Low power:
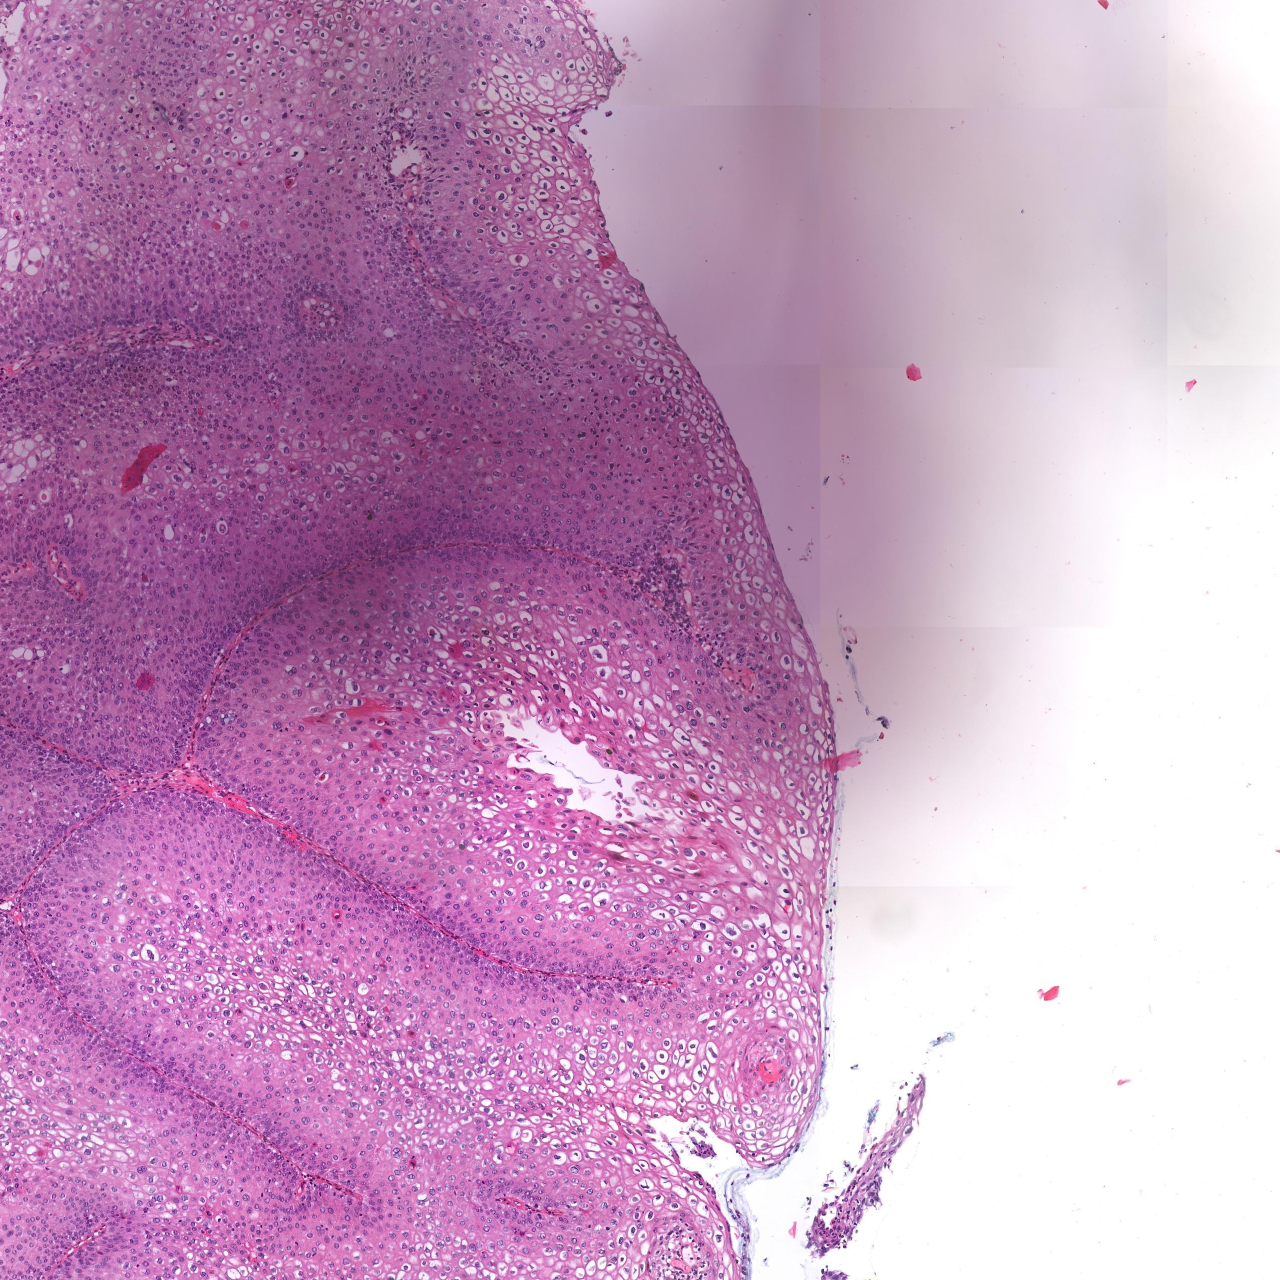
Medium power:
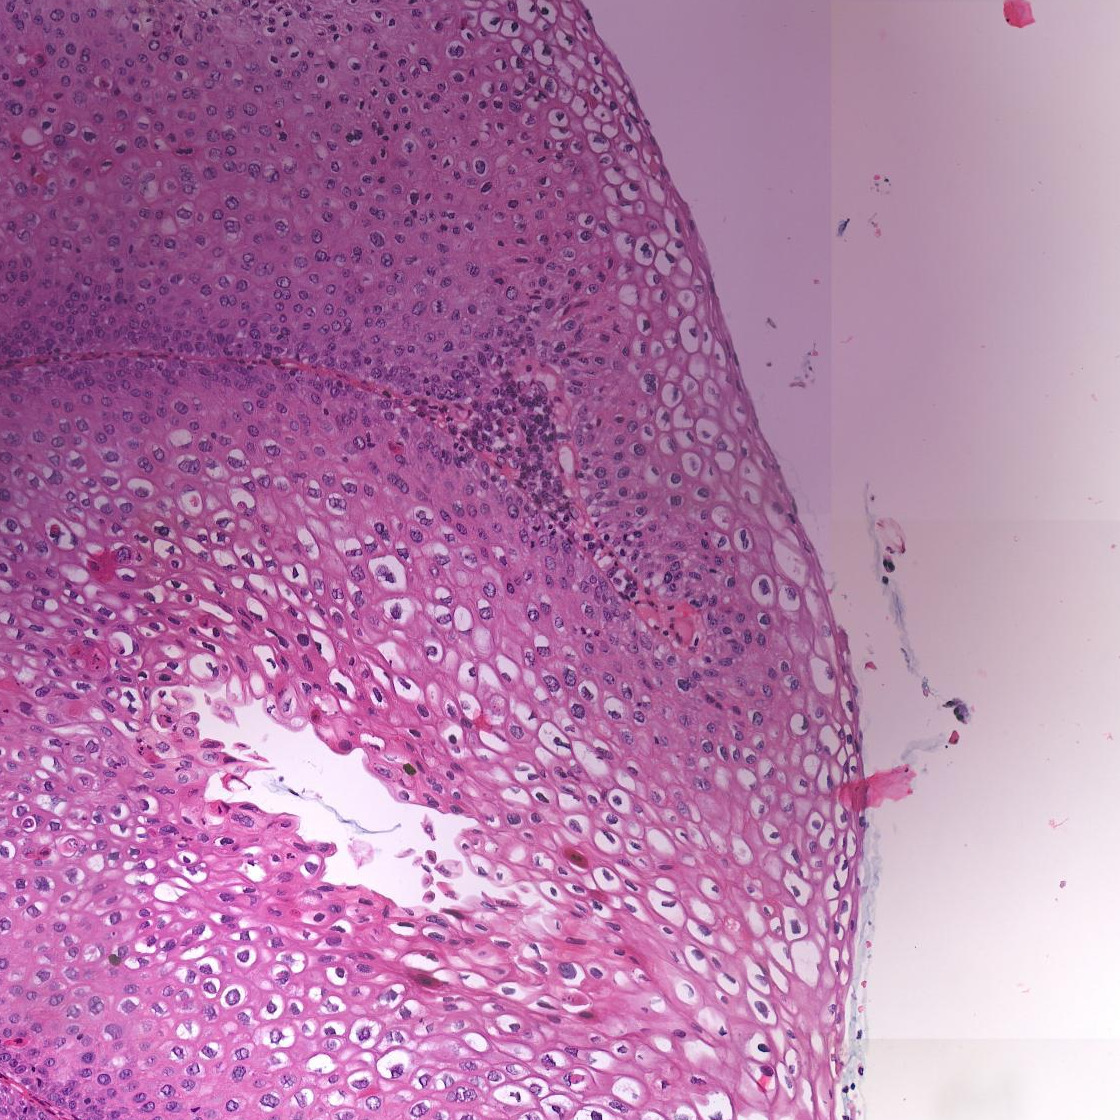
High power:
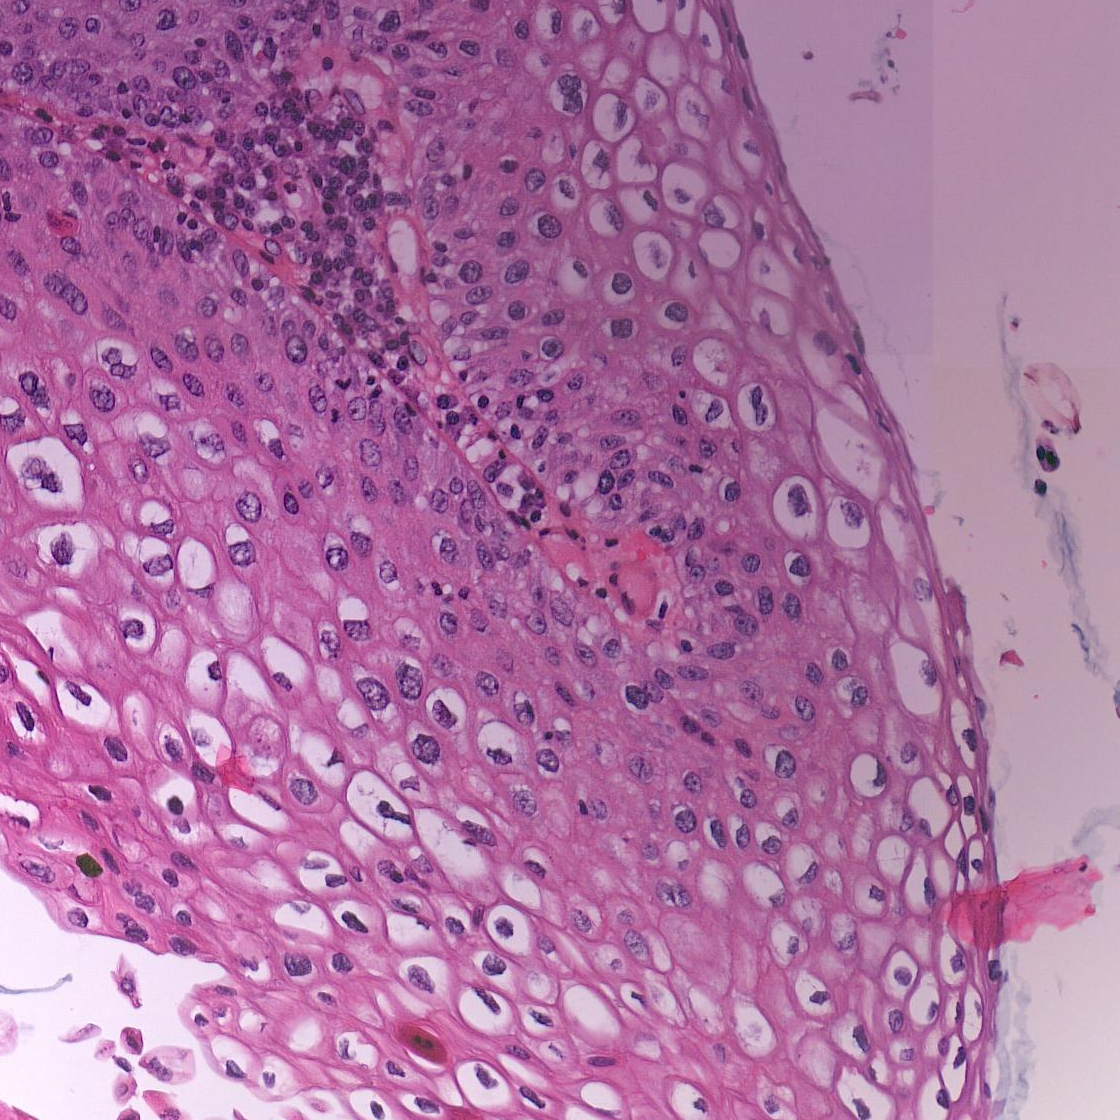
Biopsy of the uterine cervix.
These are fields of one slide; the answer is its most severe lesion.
Low-grade squamous intraepithelial lesion.